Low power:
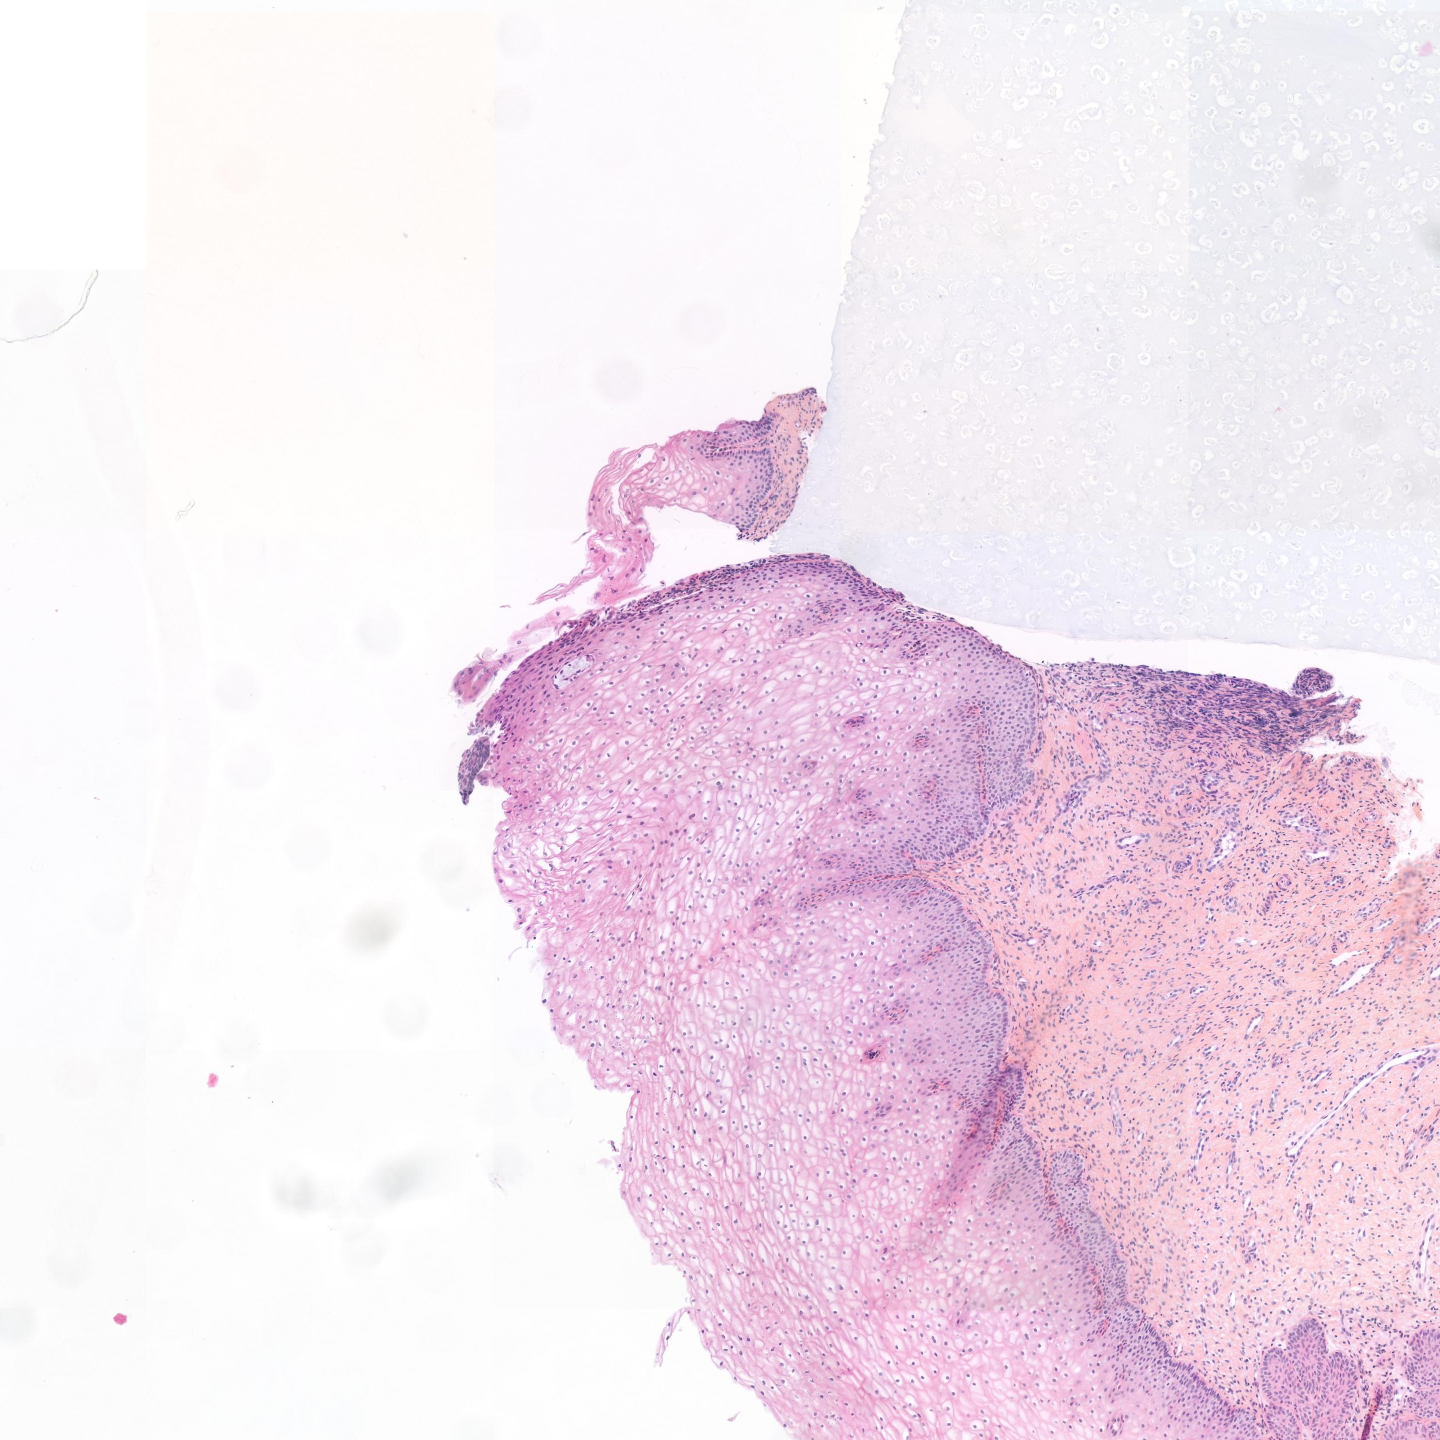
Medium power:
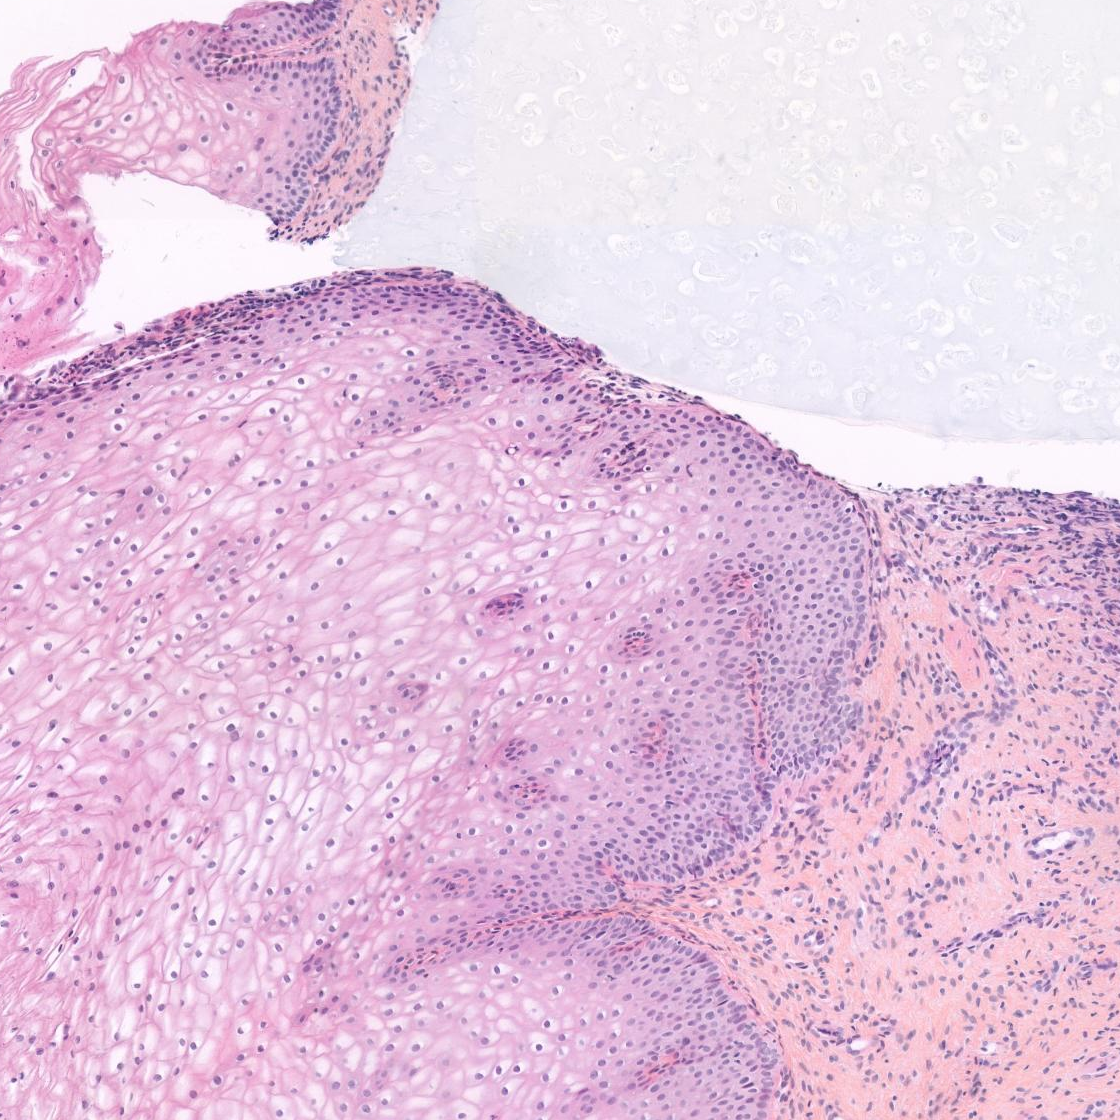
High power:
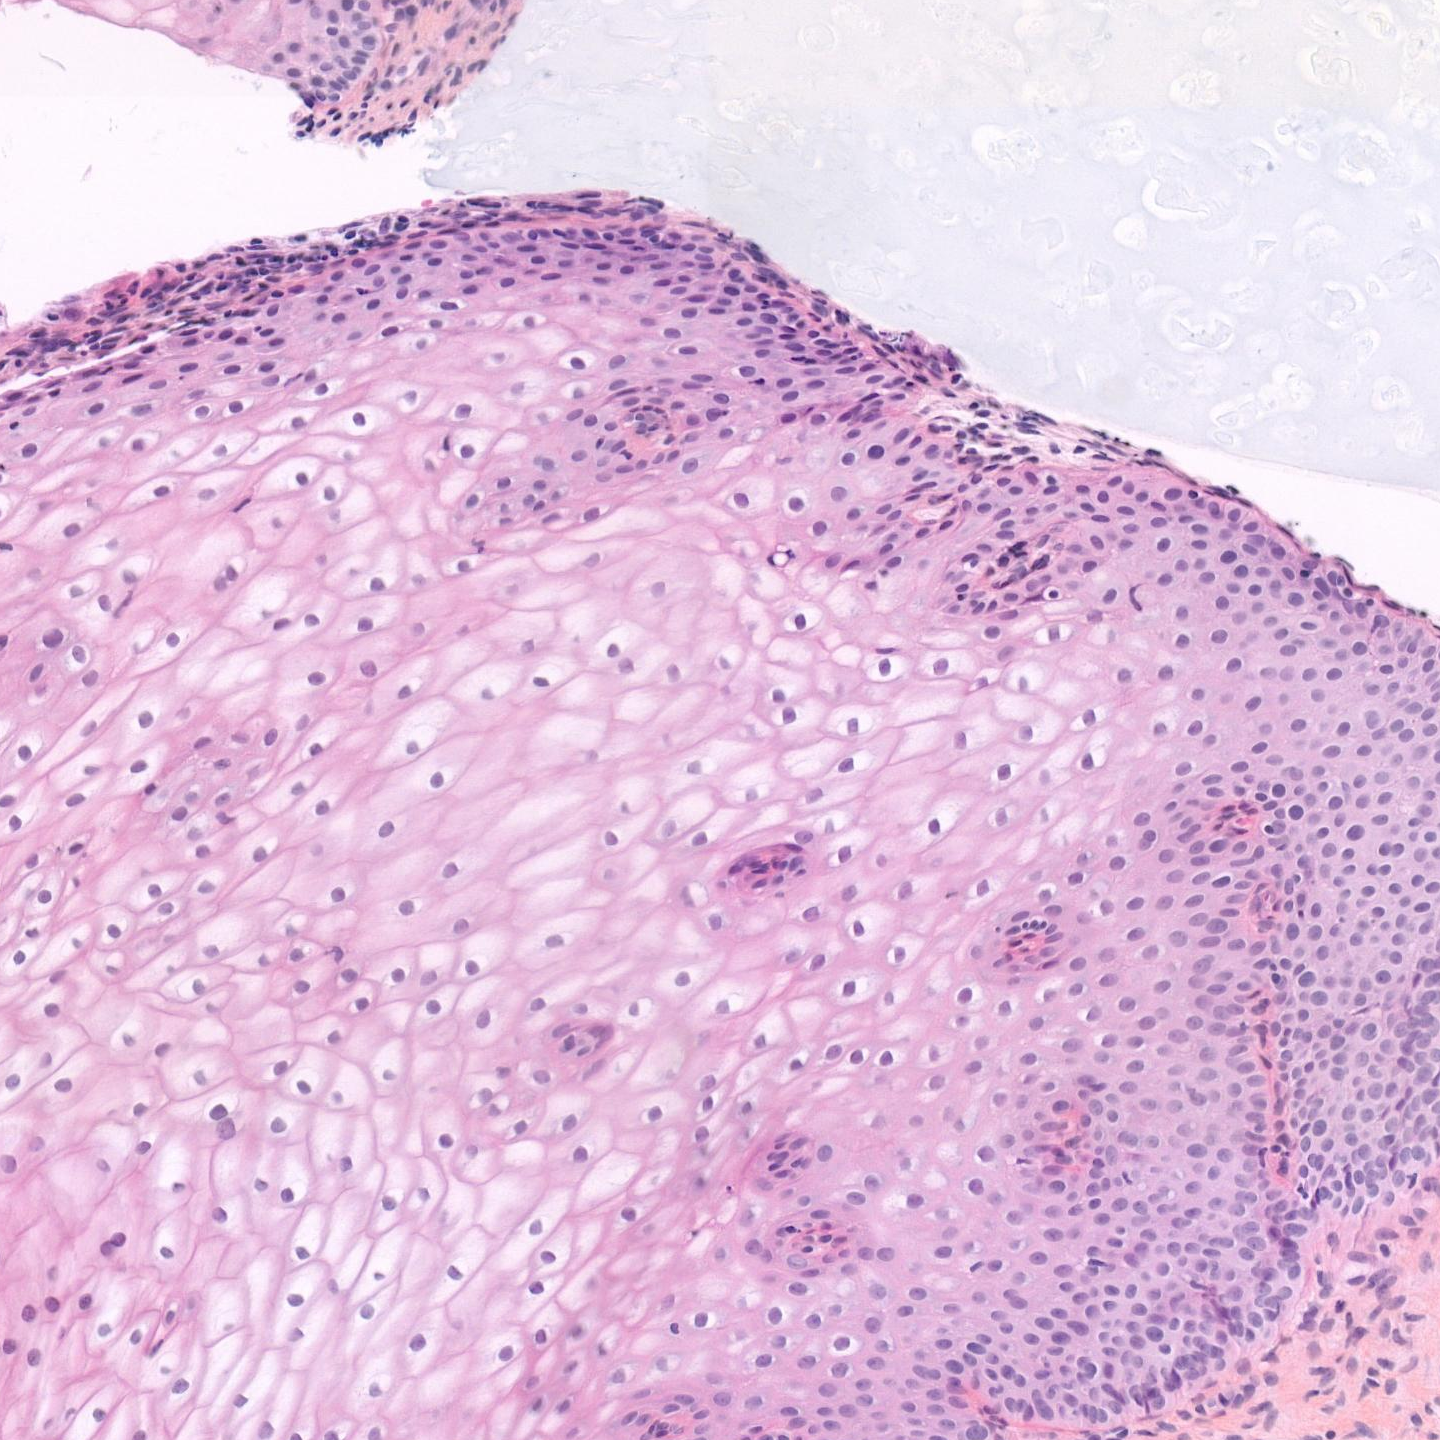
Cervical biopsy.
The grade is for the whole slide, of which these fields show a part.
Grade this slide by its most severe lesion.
Slide grade: benign (normal or subnormal).